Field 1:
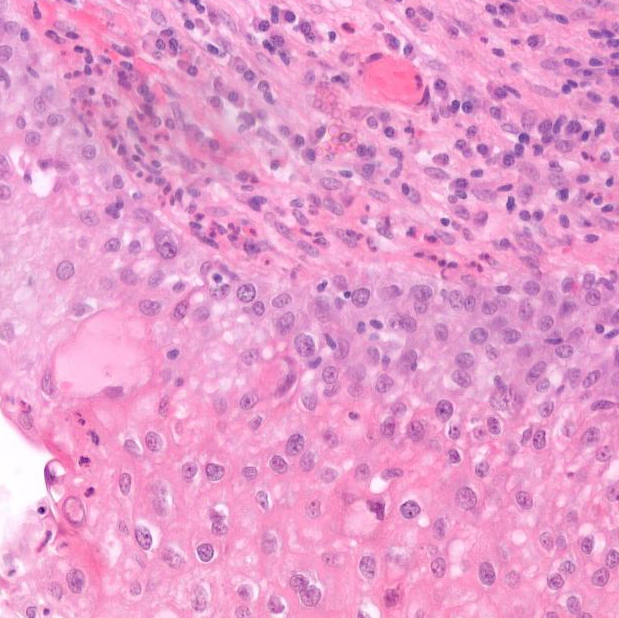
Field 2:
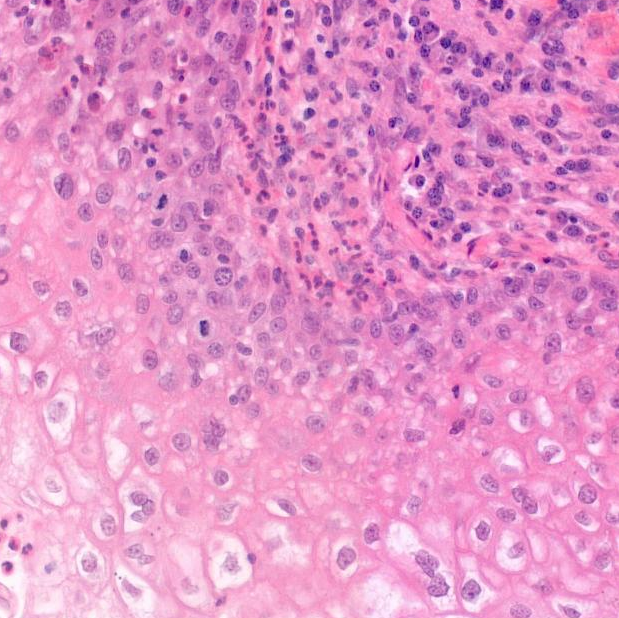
Cervical biopsy.
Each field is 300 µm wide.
Field 1: LSIL (low-grade squamous intraepithelial lesion).
Field 2: LSIL (low-grade squamous intraepithelial lesion).